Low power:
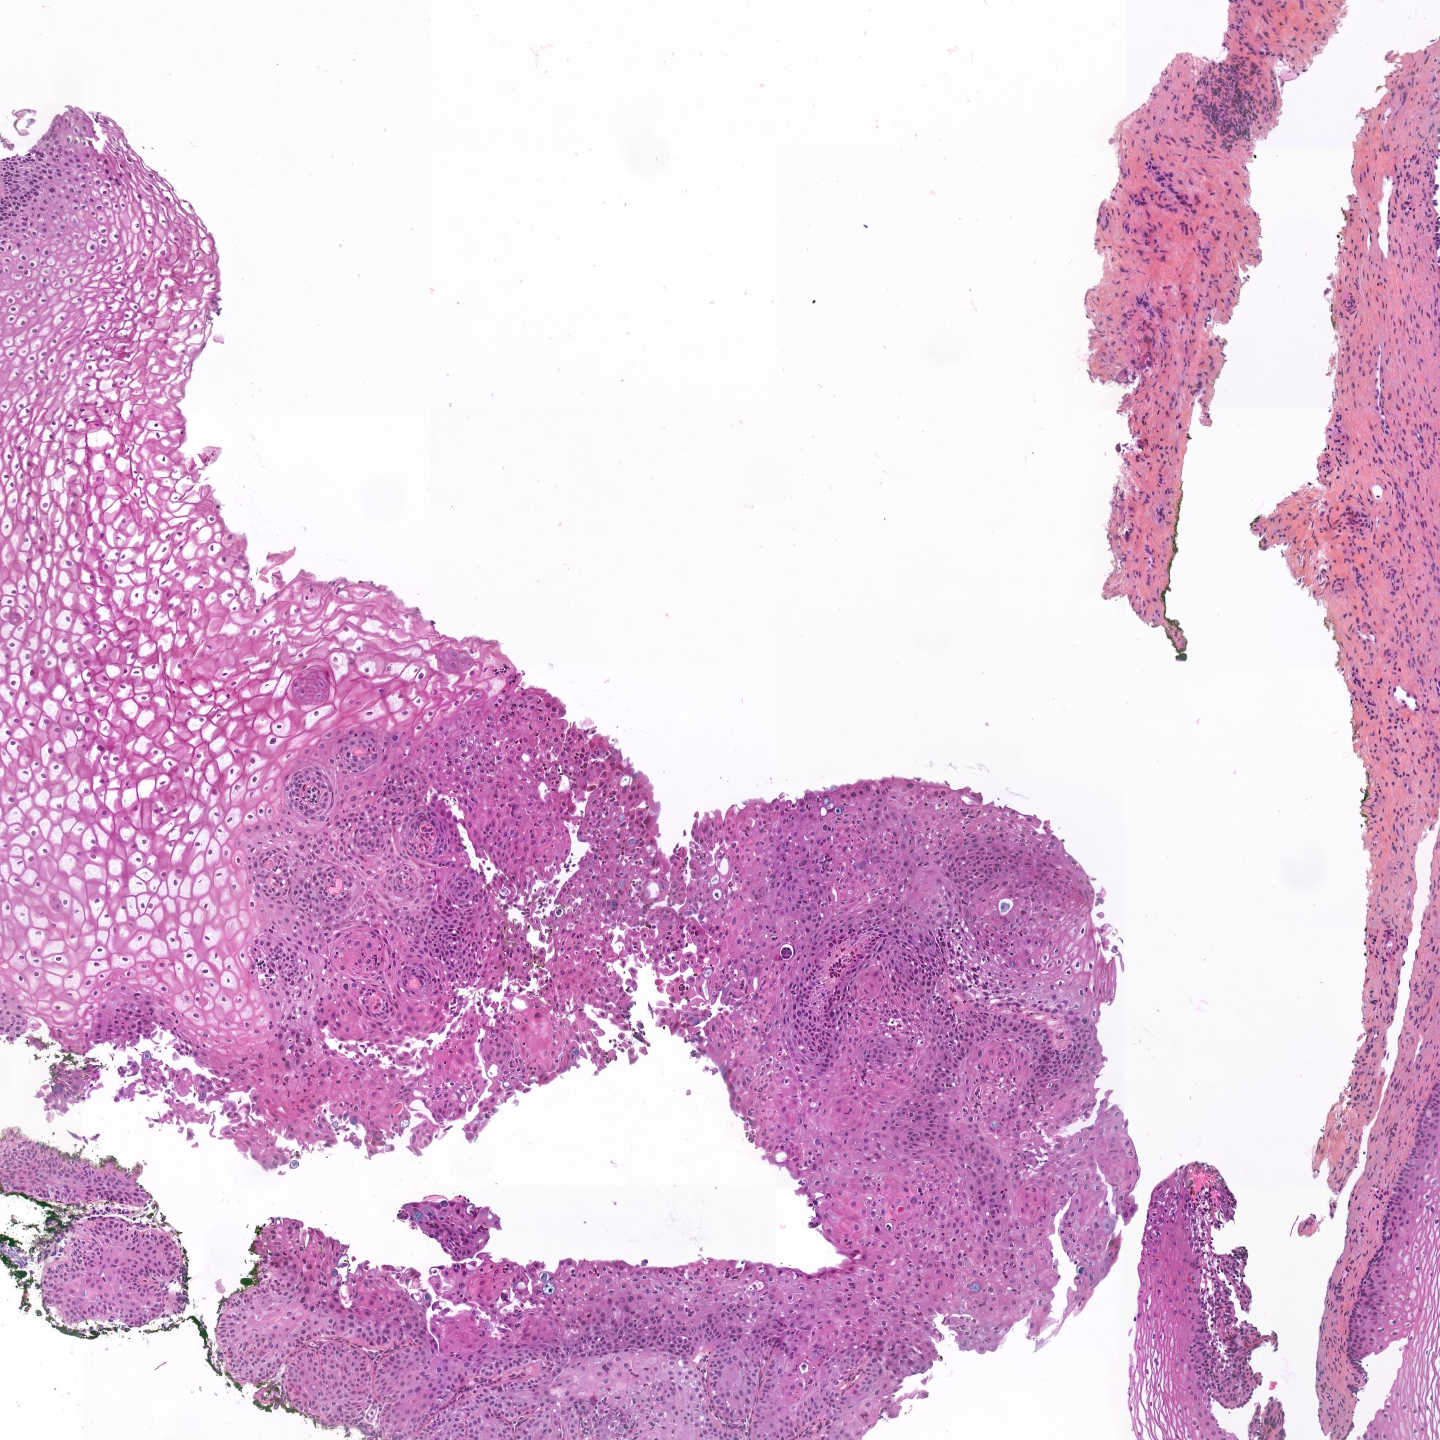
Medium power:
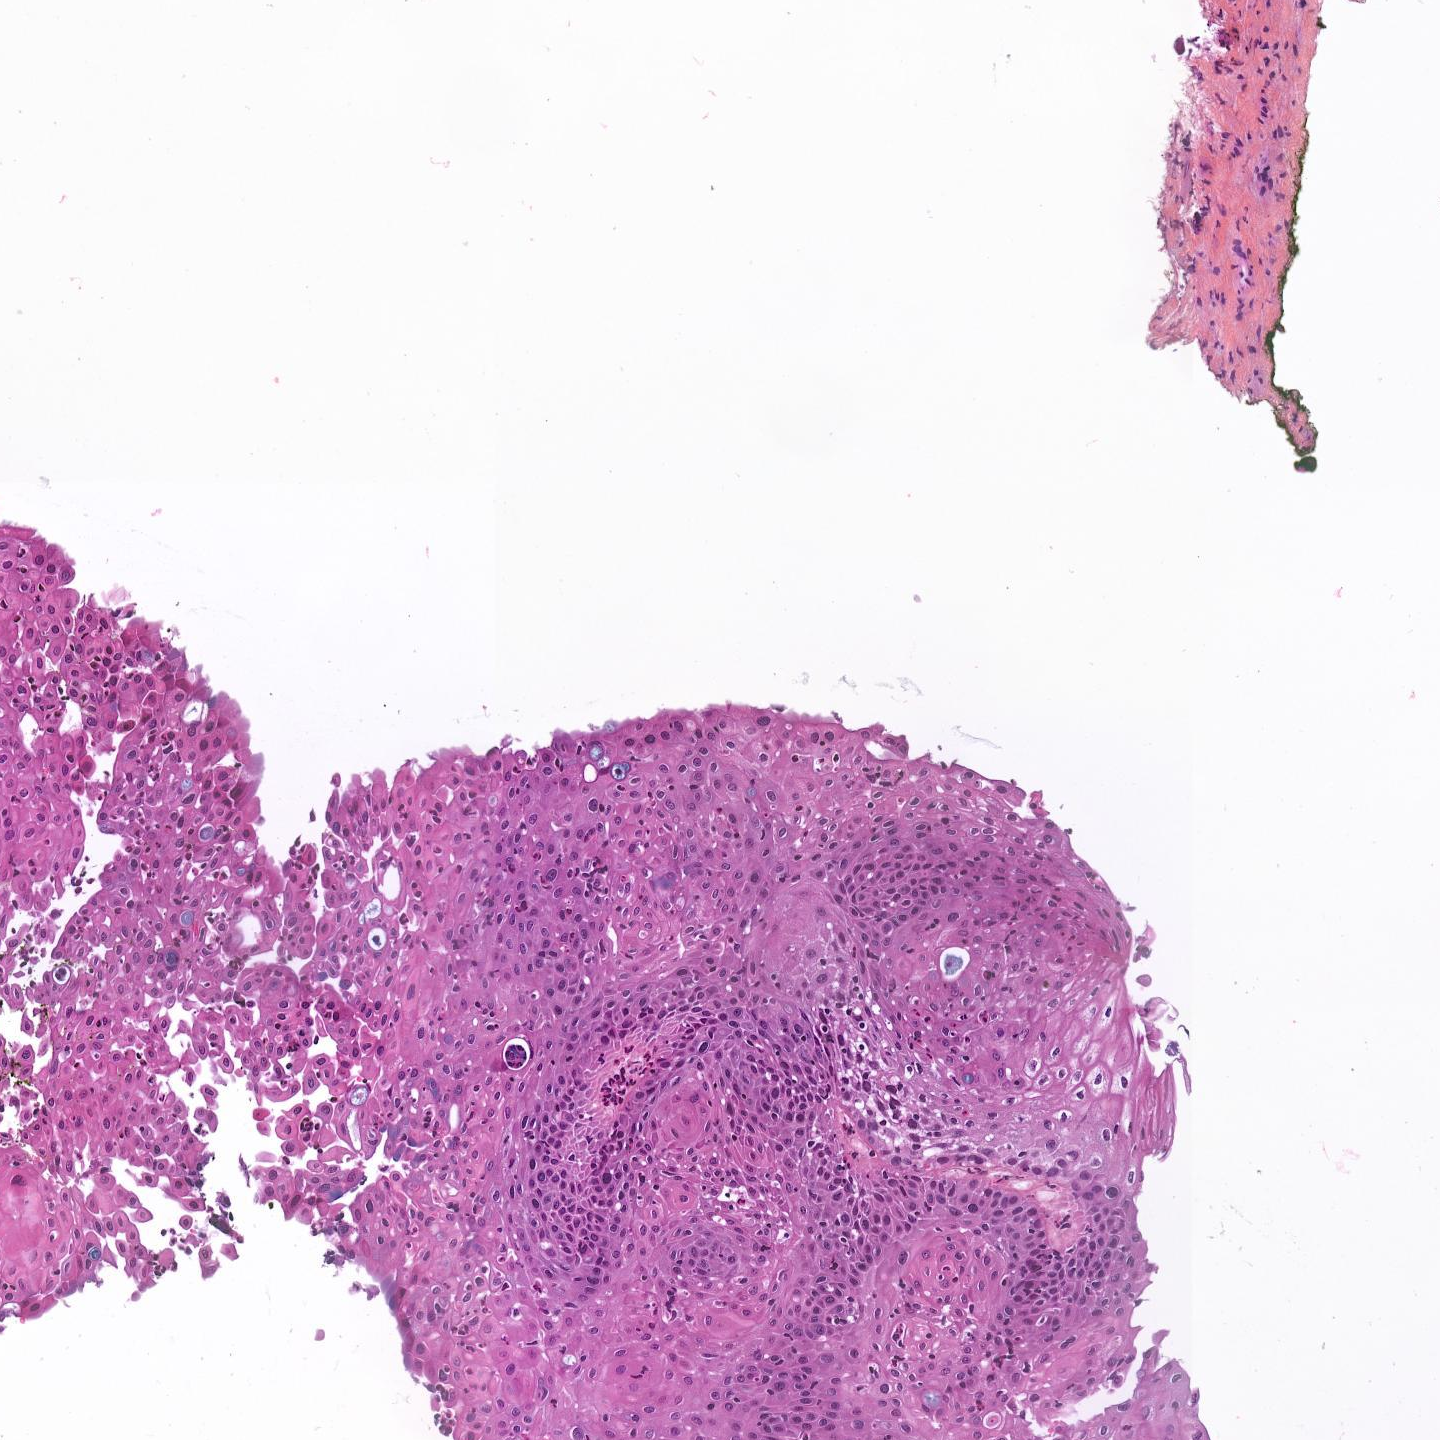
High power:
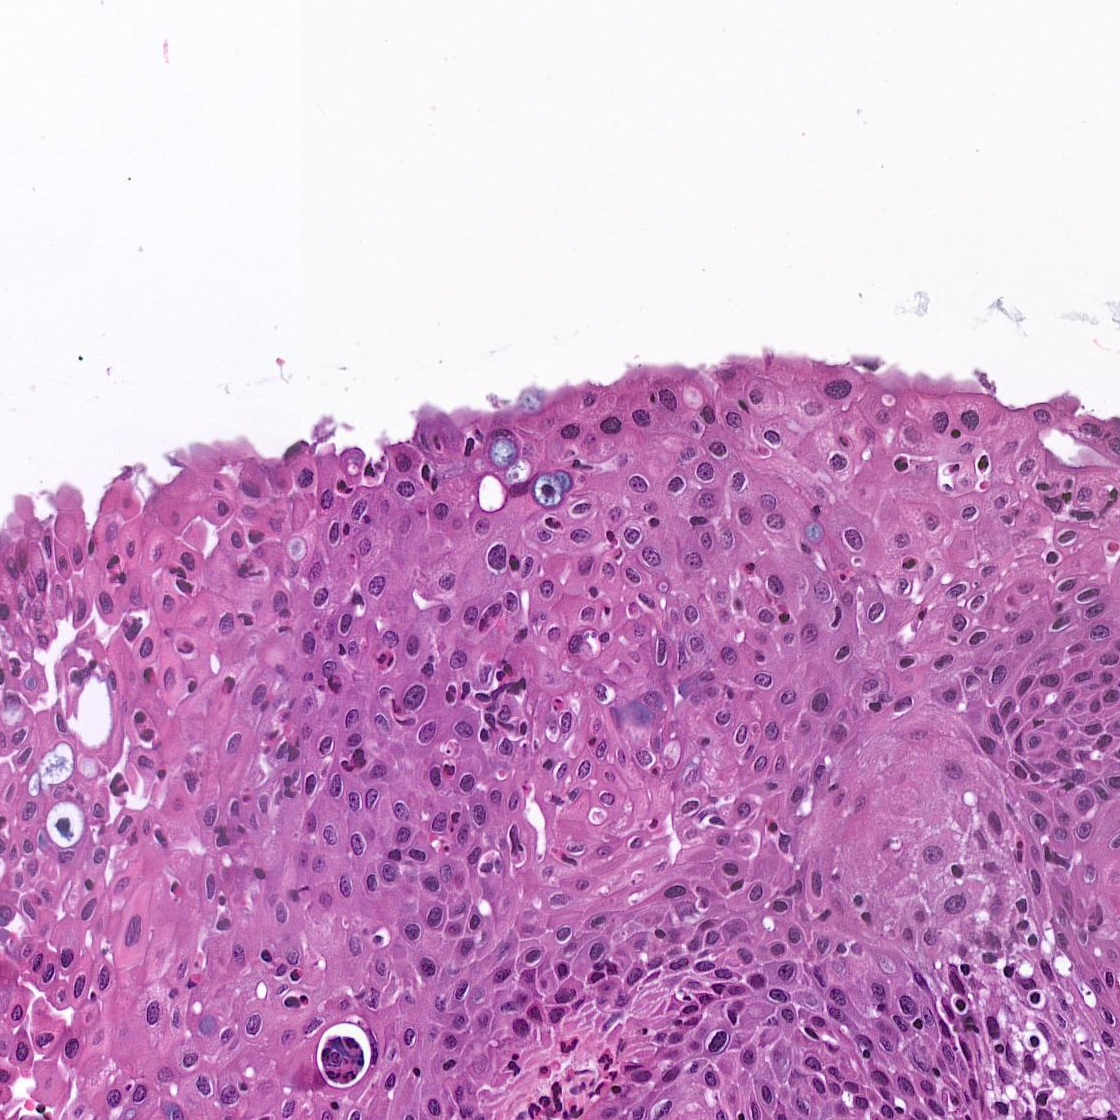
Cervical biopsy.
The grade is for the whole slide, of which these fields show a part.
Slide grade: LSIL (low-grade squamous intraepithelial lesion).